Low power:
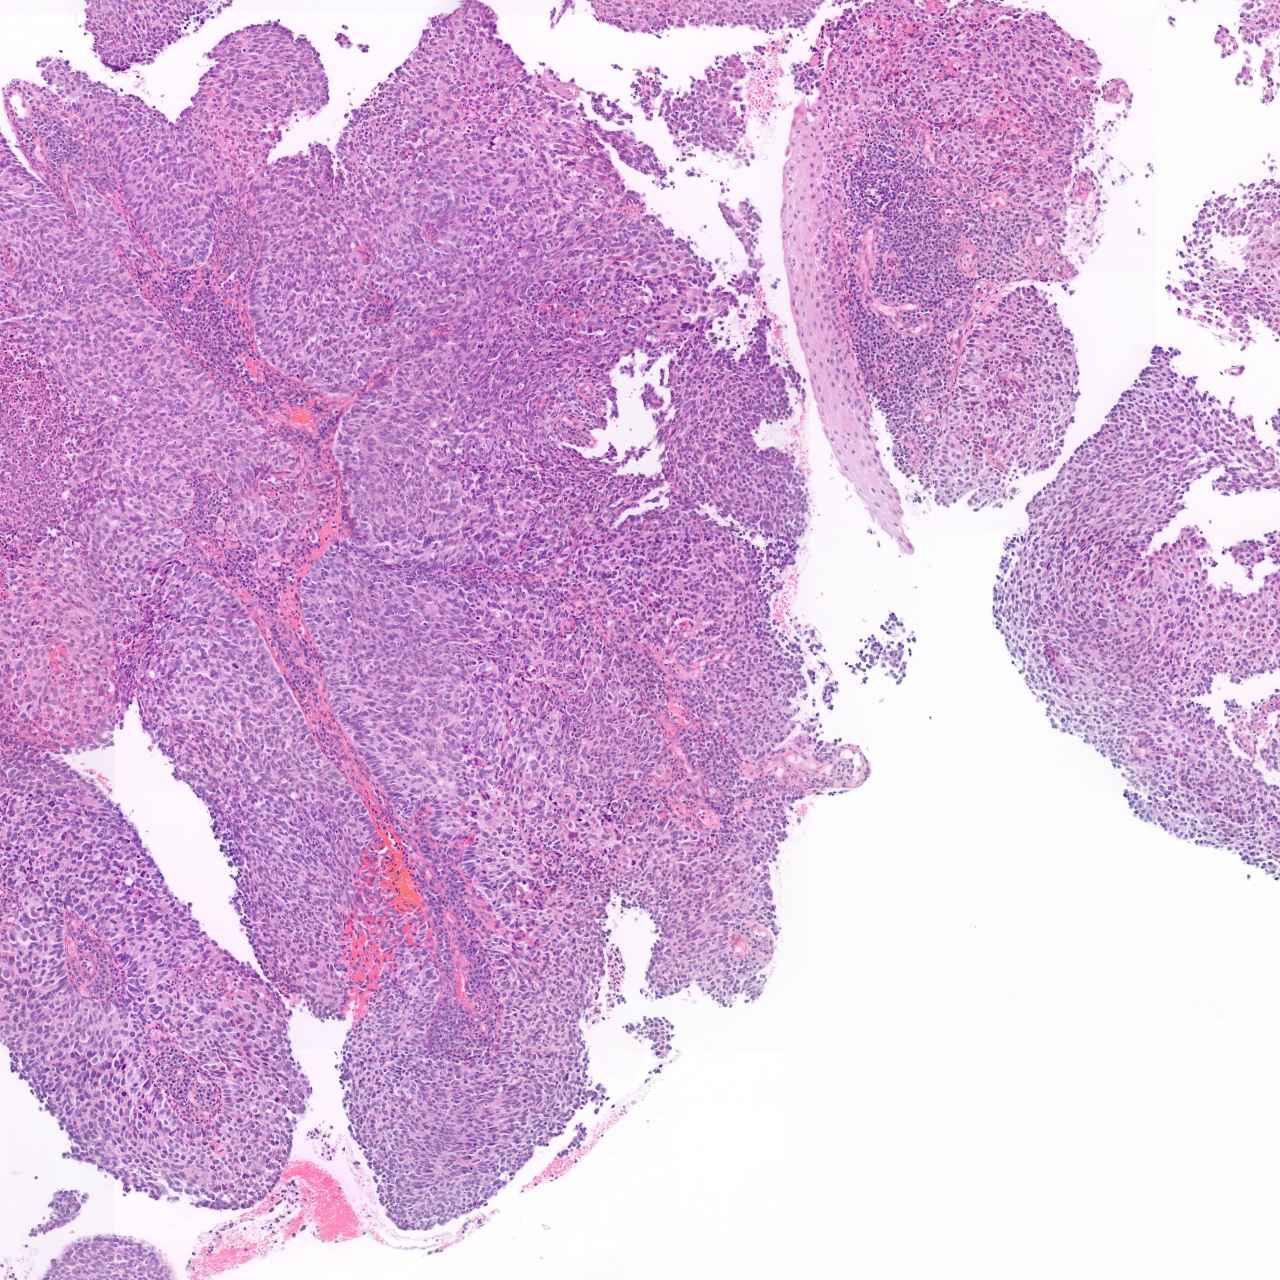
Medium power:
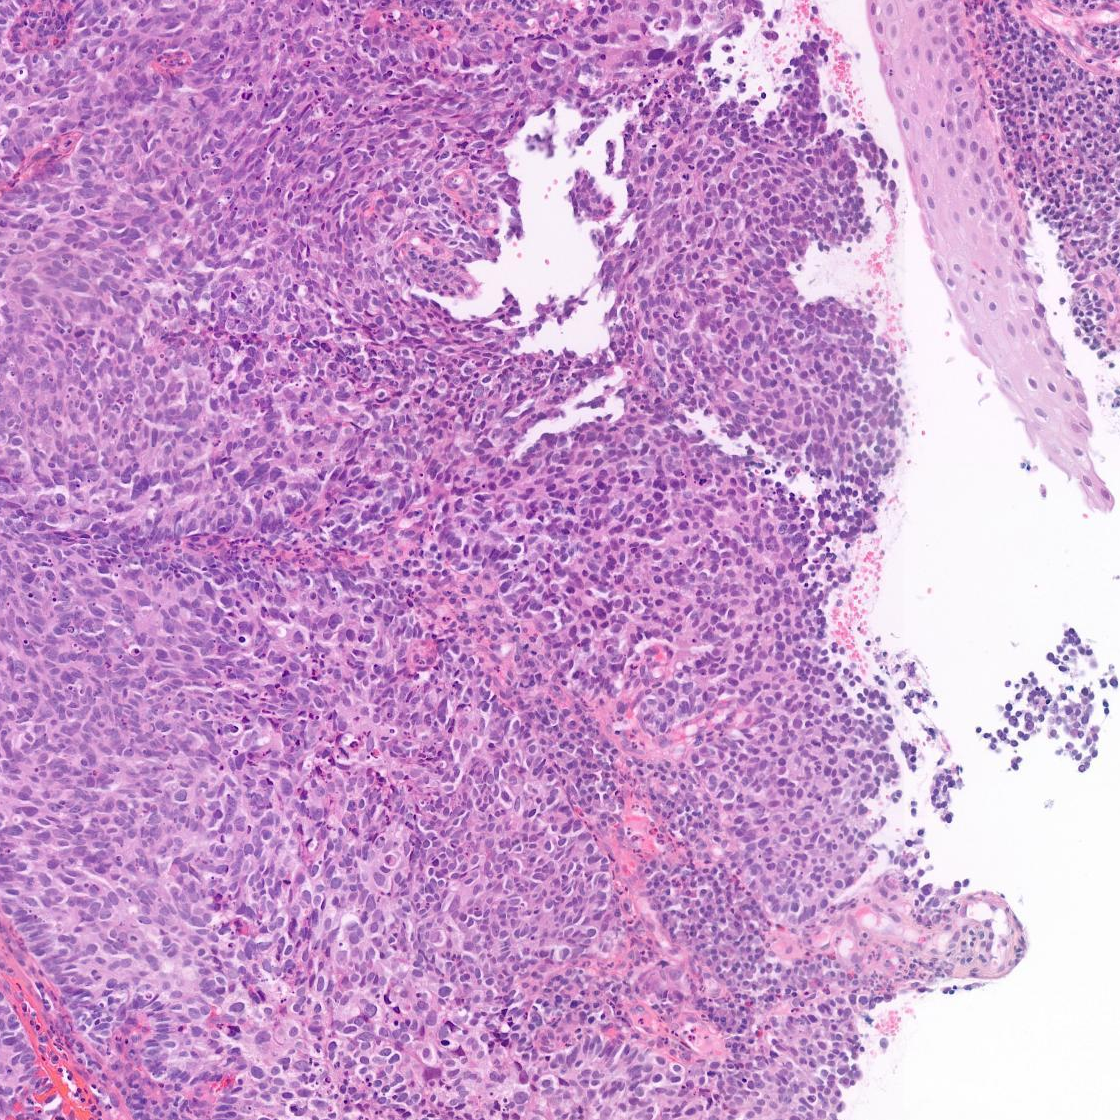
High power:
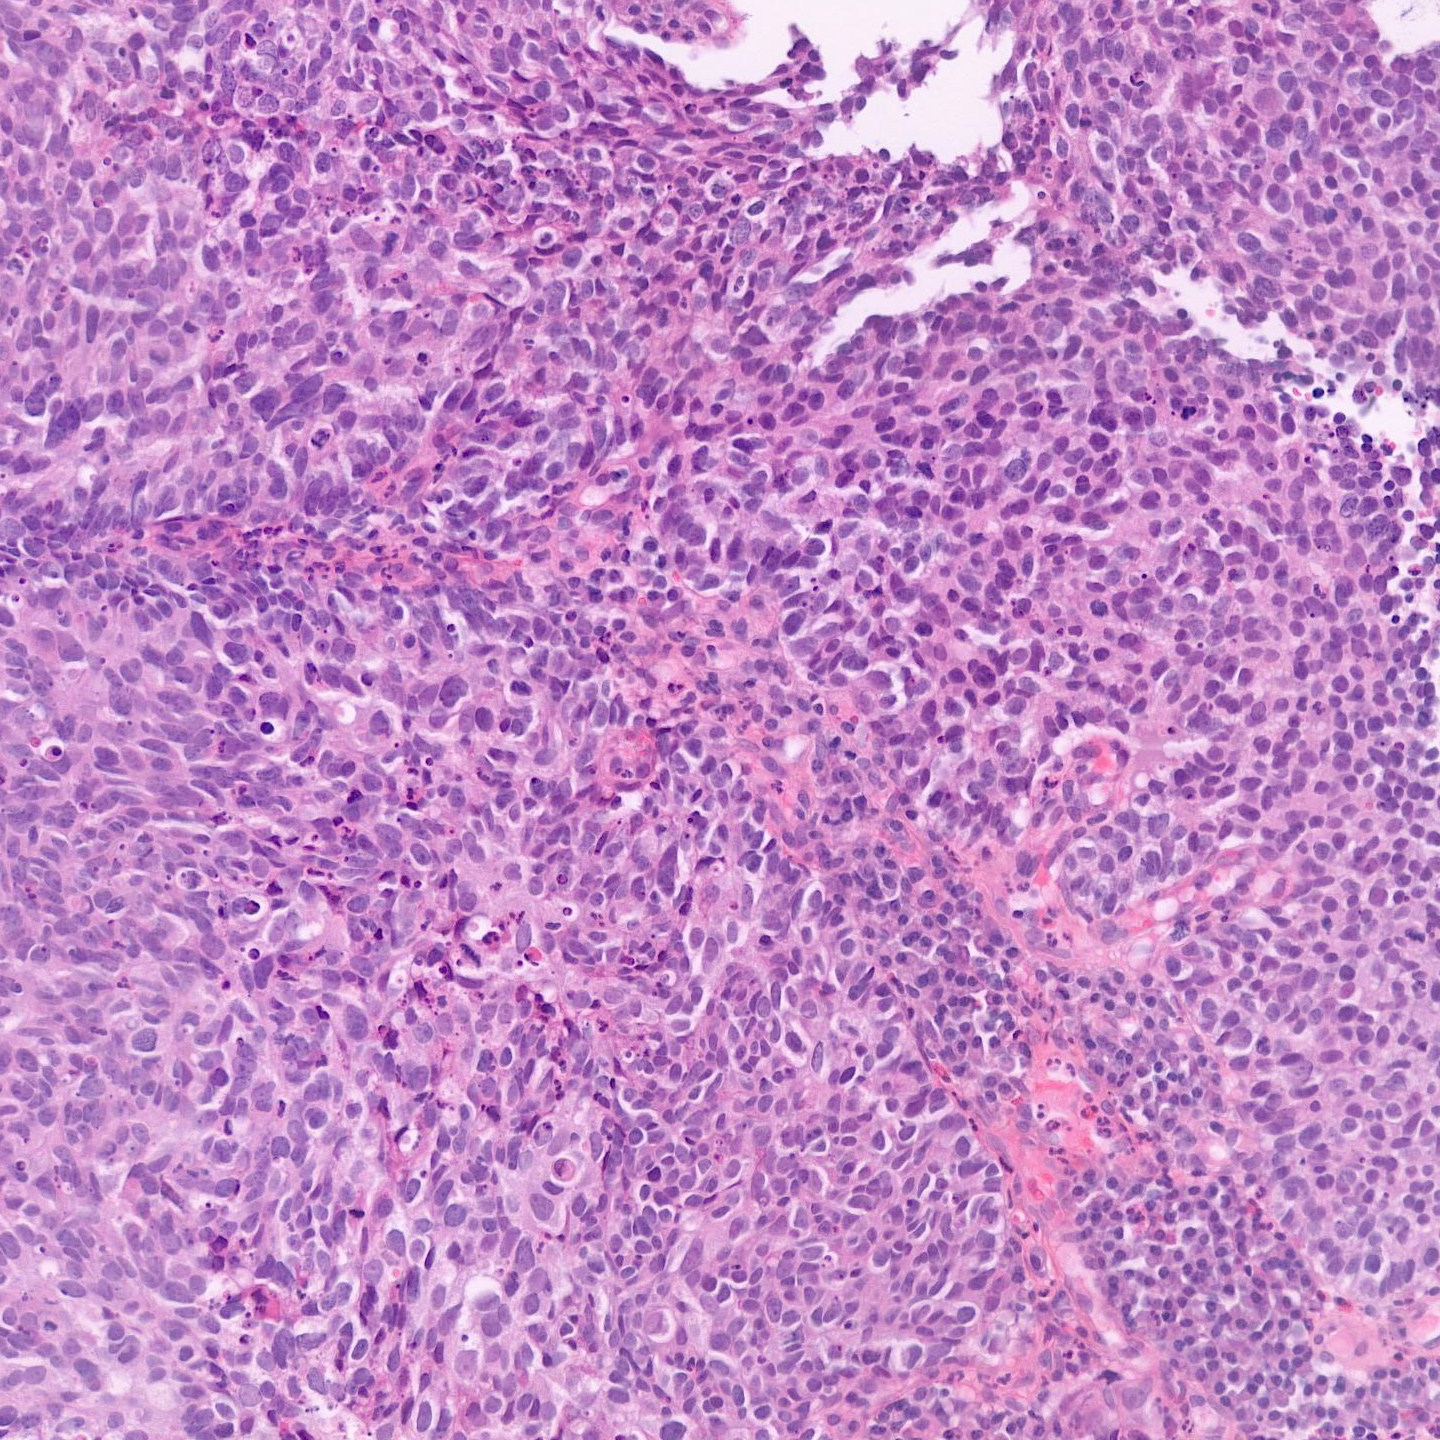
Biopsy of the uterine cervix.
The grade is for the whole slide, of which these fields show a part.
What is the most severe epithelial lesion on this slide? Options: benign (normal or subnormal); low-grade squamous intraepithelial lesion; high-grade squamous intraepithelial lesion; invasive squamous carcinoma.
Invasive squamous carcinoma.